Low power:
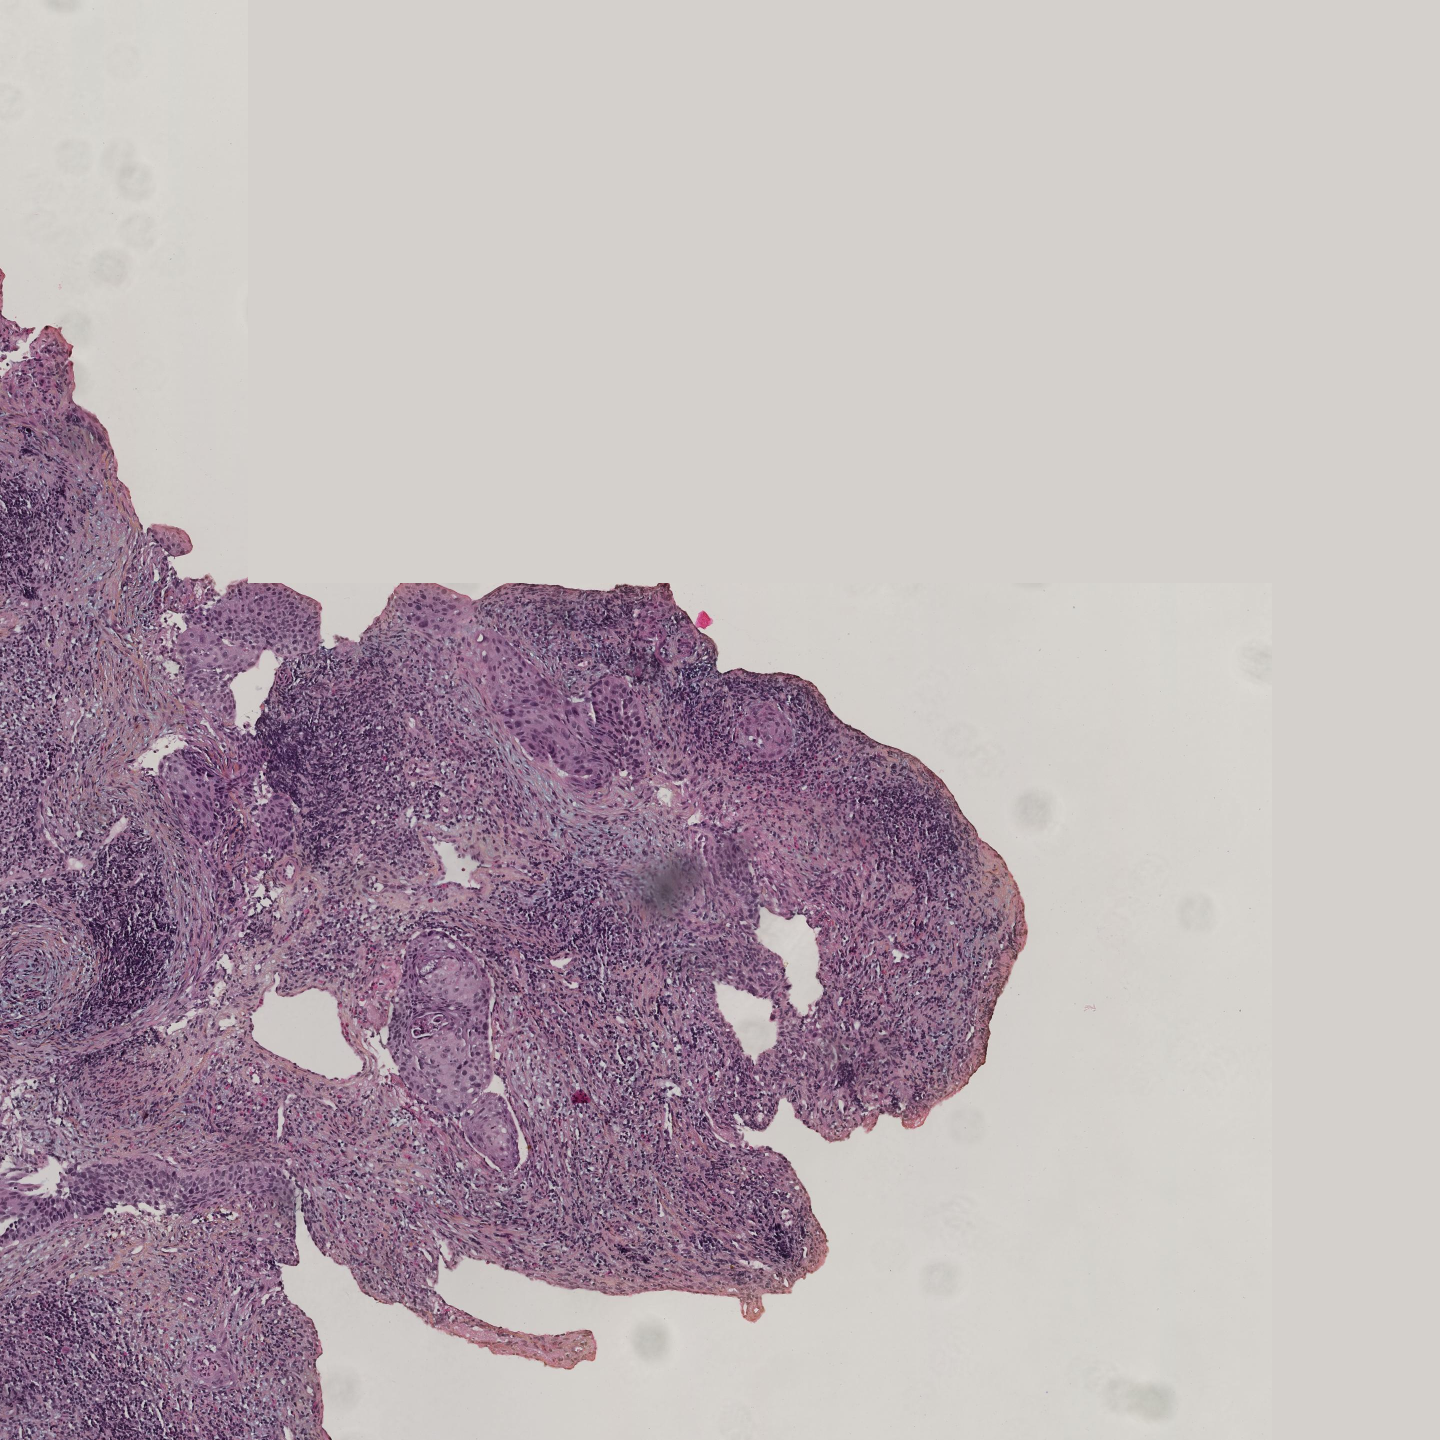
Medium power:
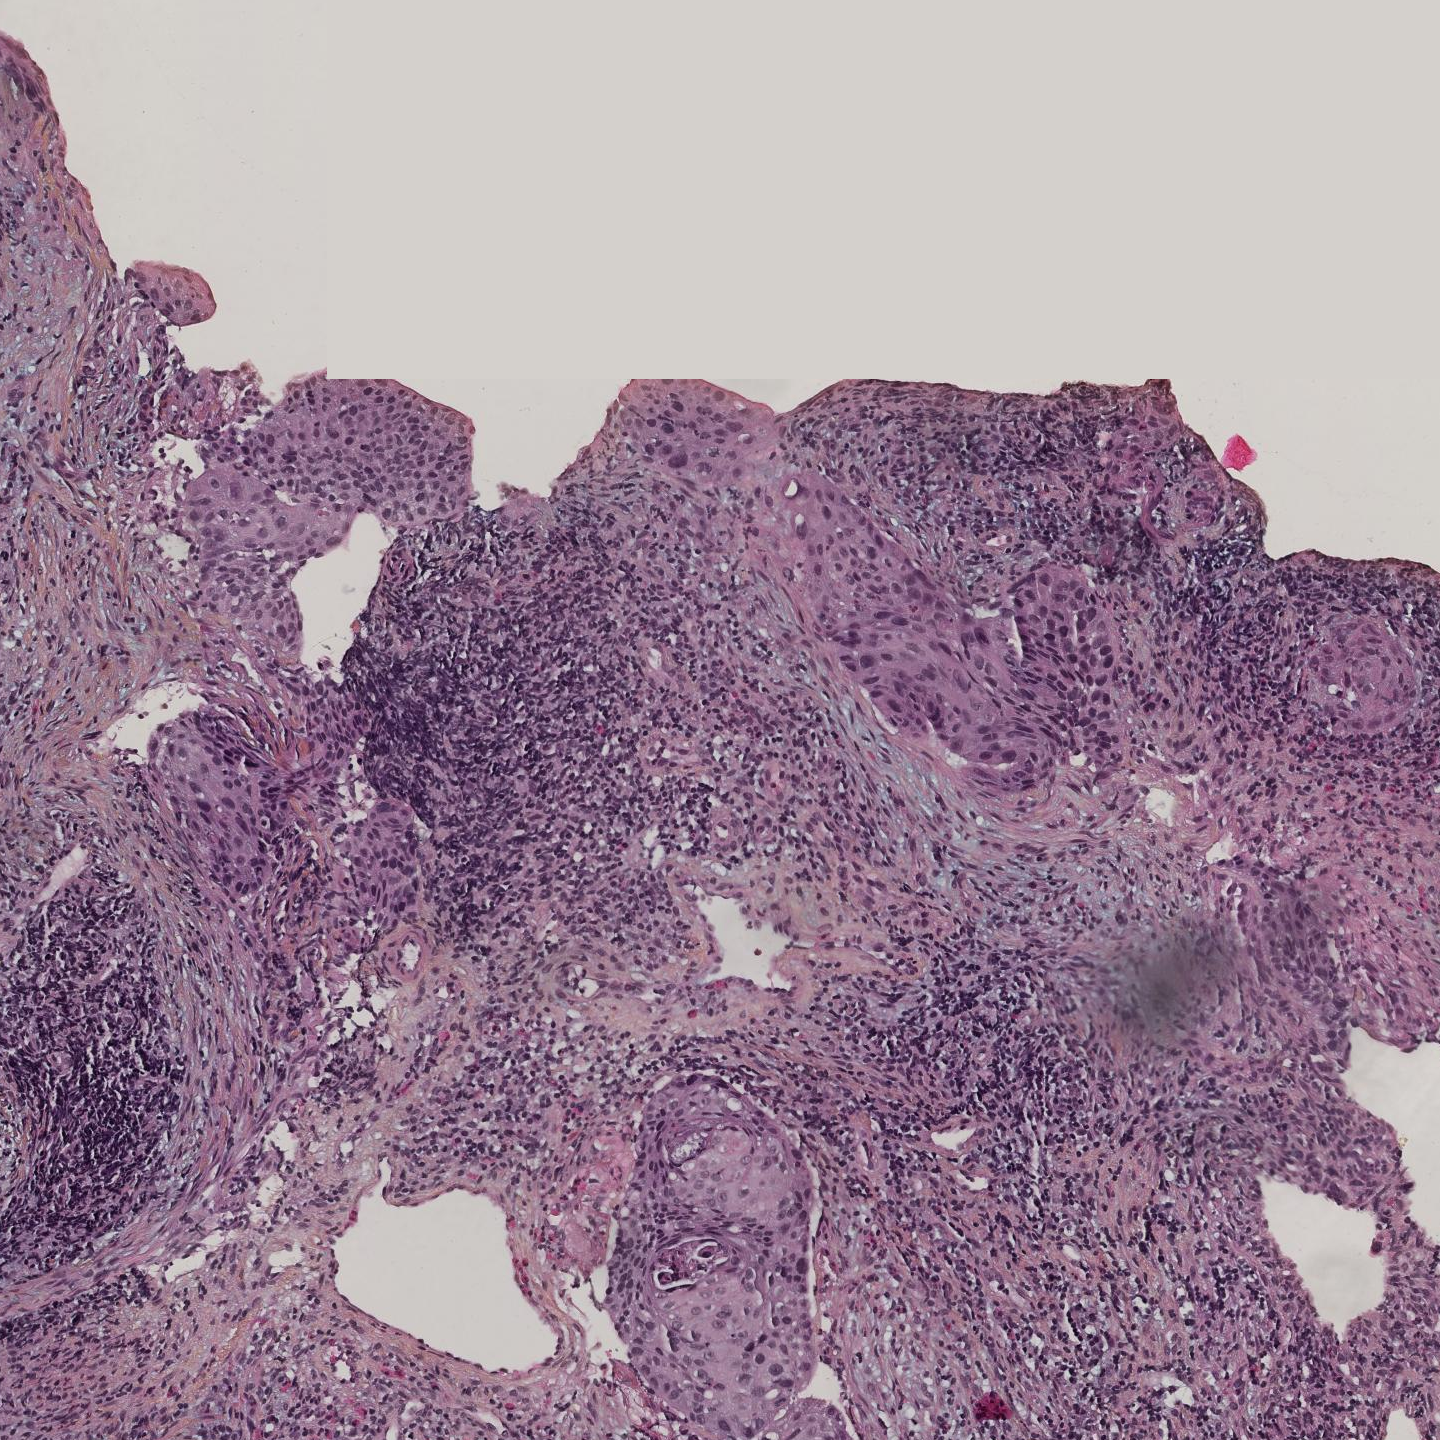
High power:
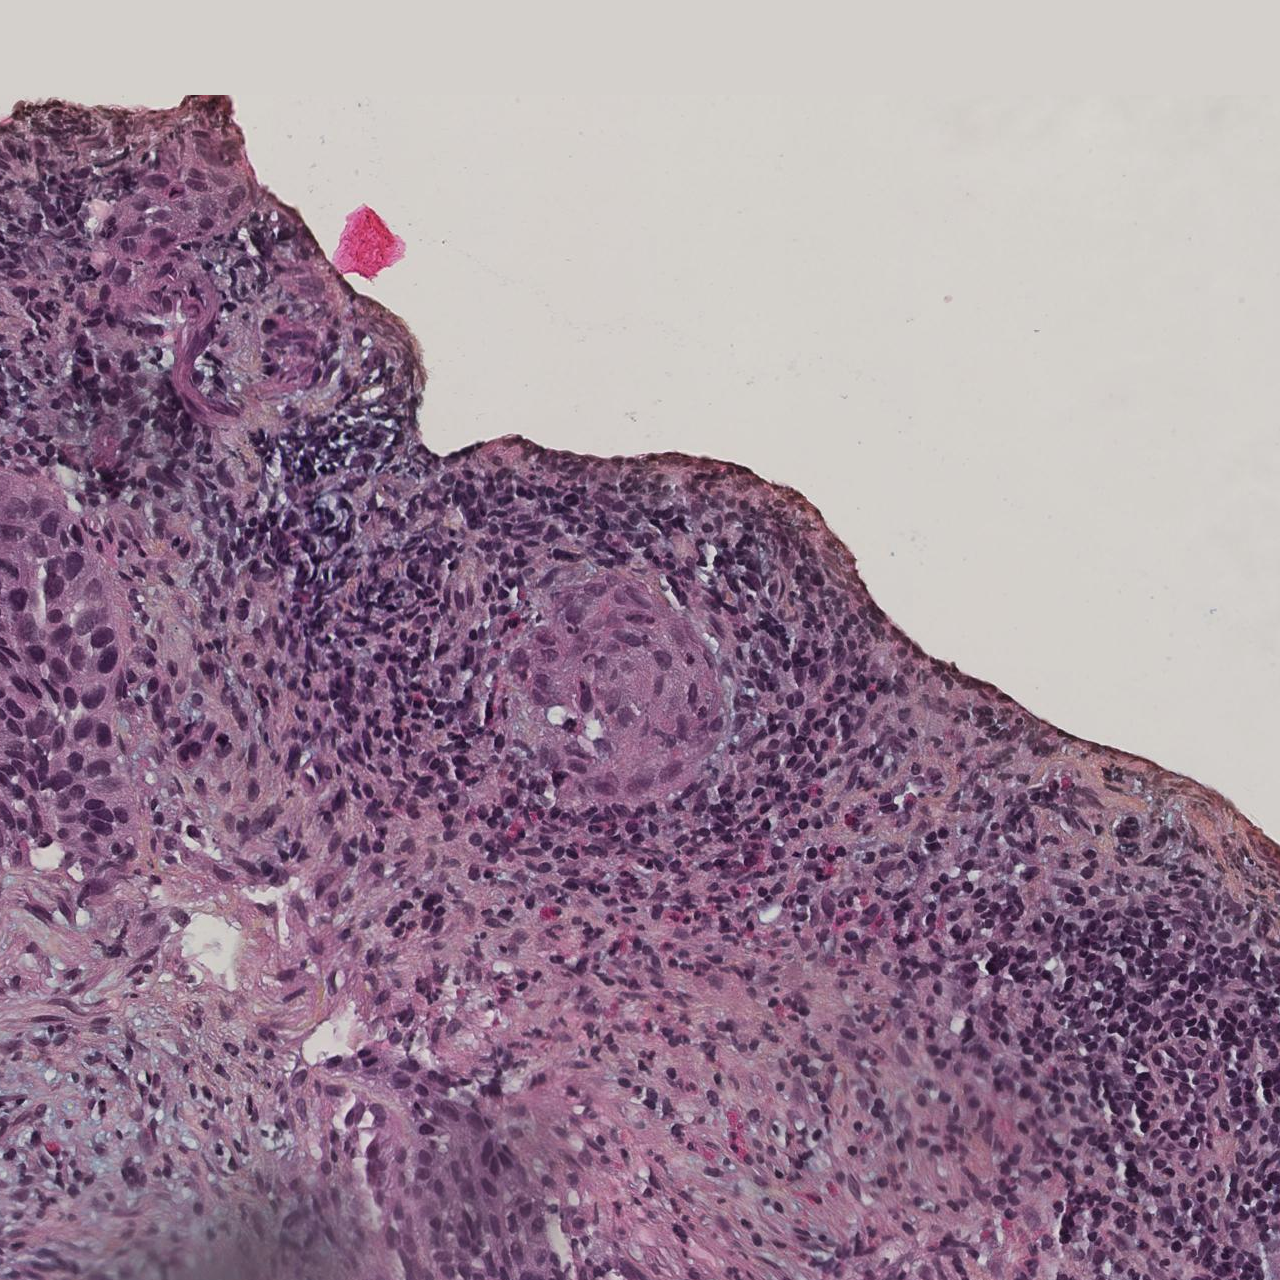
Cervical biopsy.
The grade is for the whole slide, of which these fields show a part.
Slide grade: invasive cancer (squamous carcinoma).